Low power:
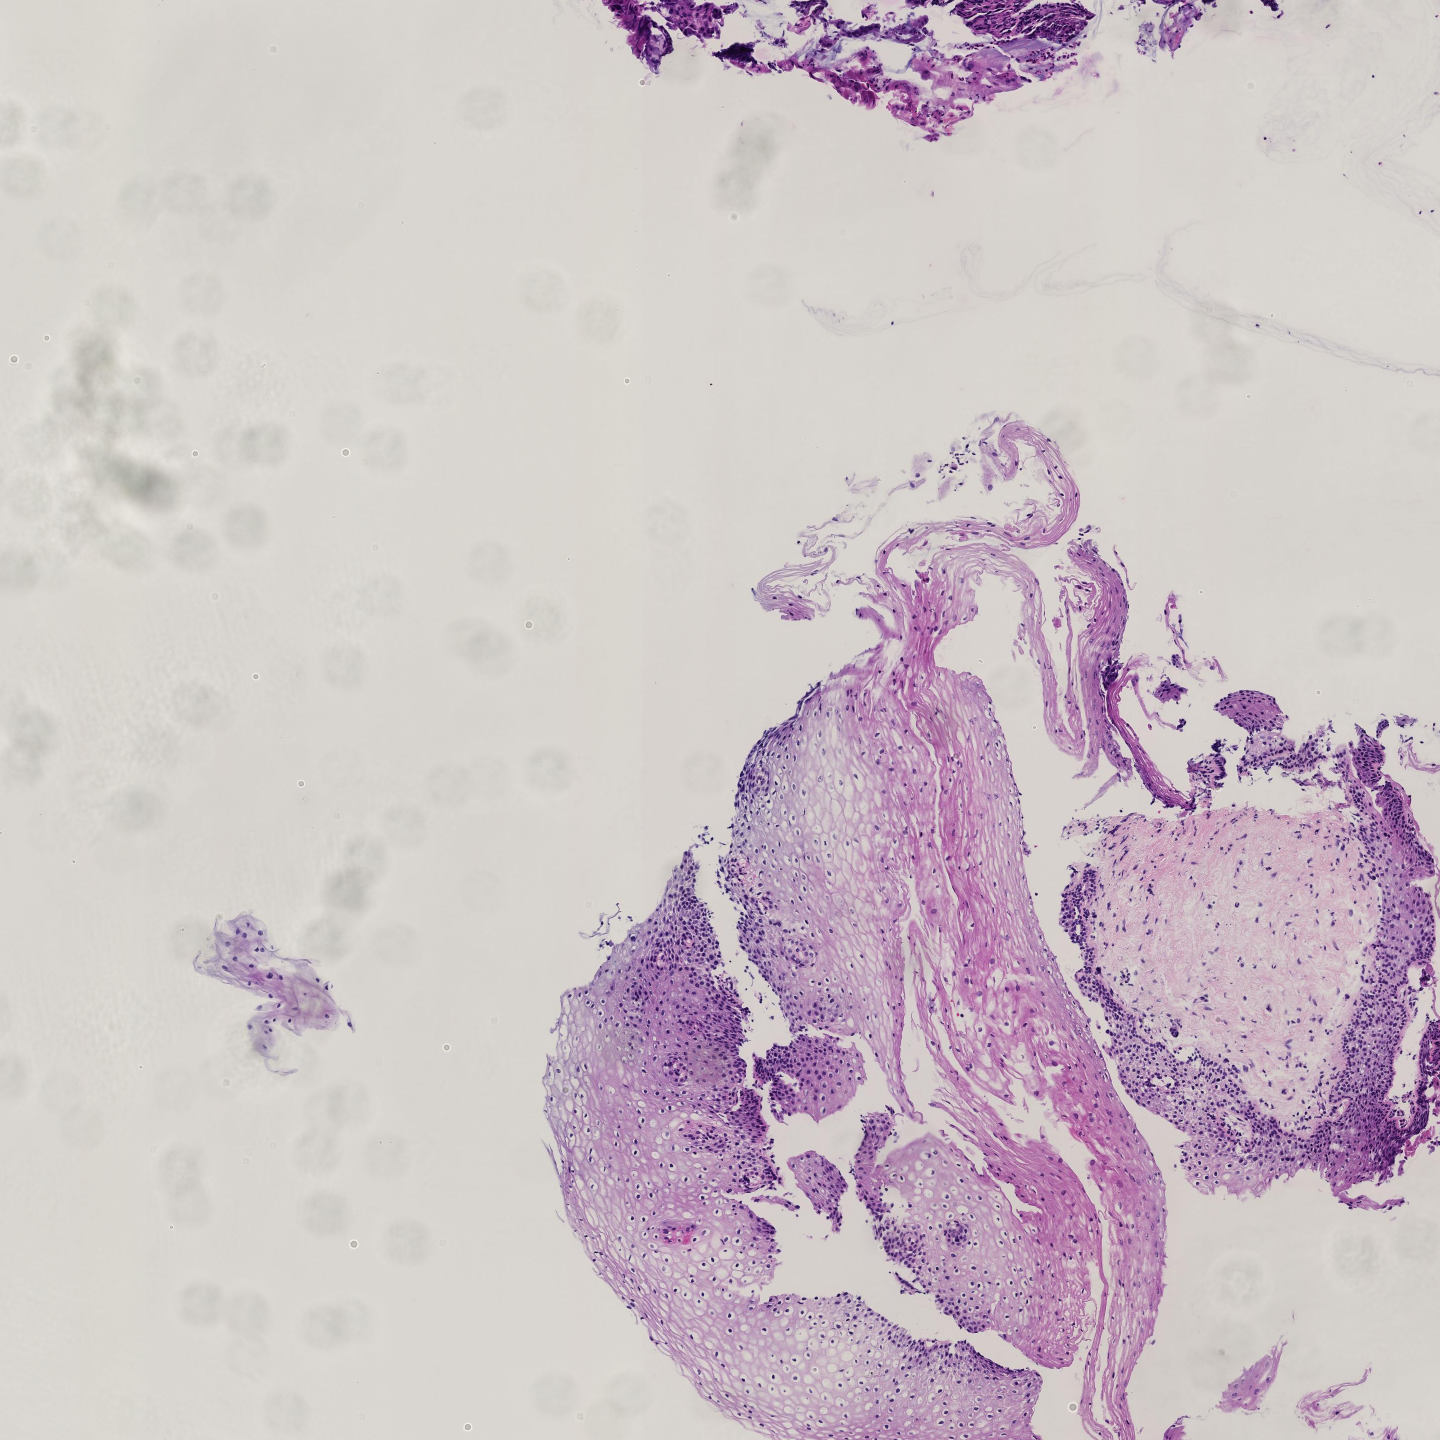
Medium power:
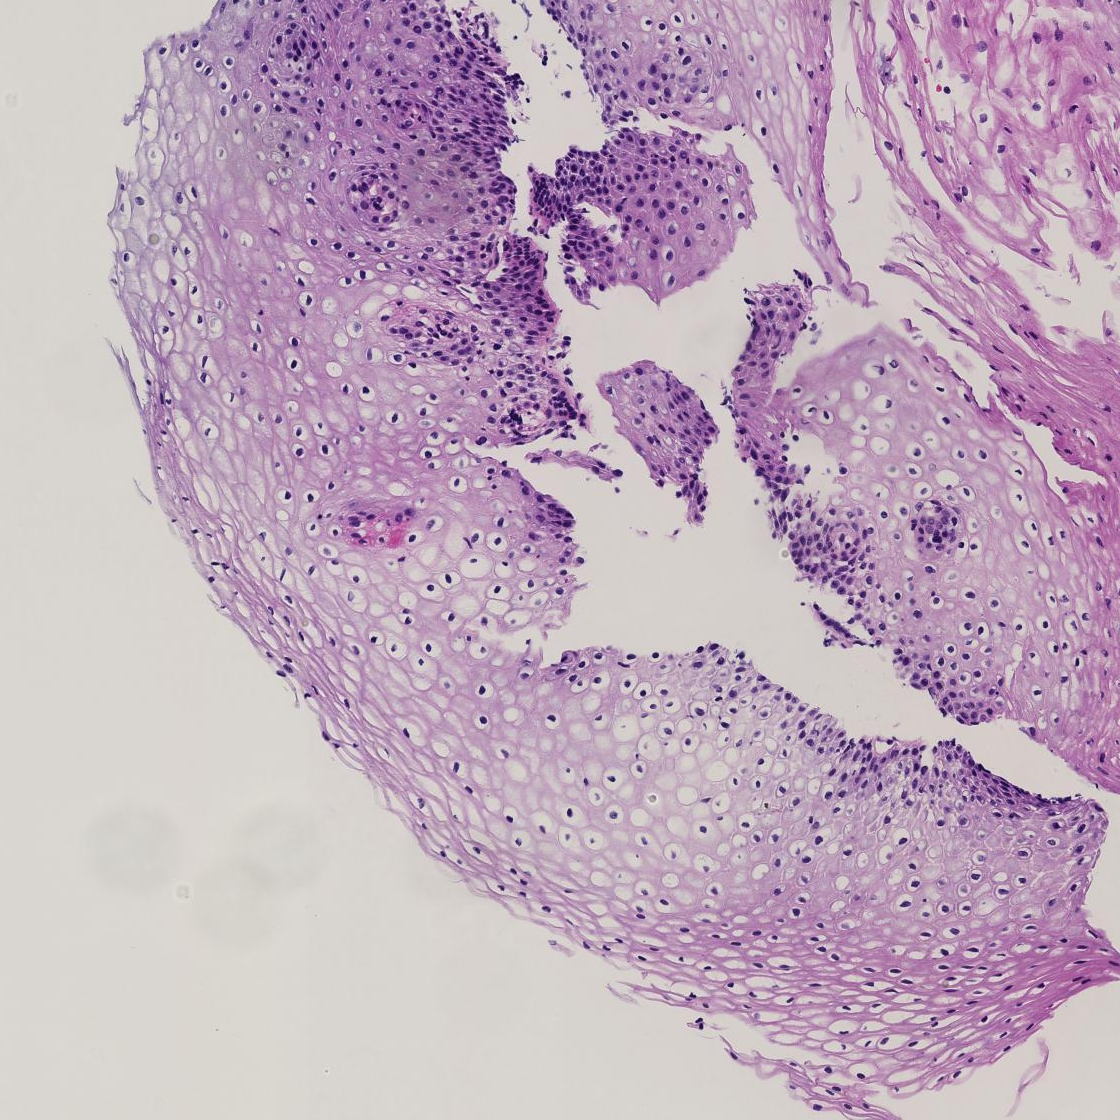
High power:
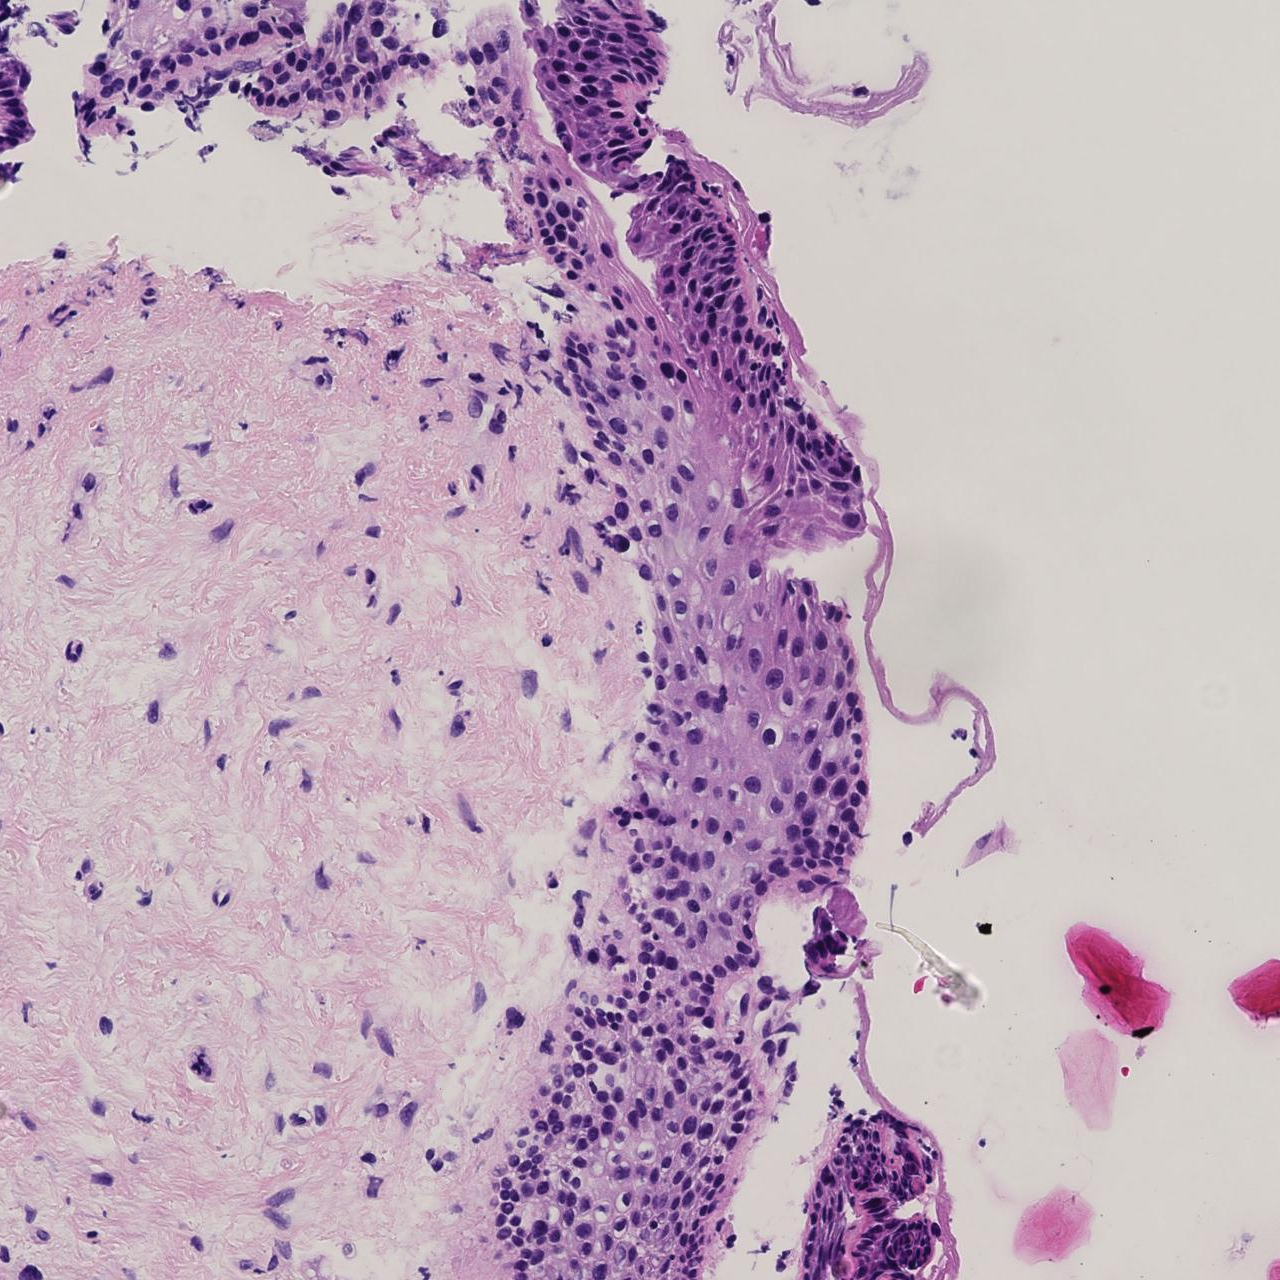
Biopsy of the uterine cervix.
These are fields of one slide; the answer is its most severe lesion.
Benign (normal or subnormal).